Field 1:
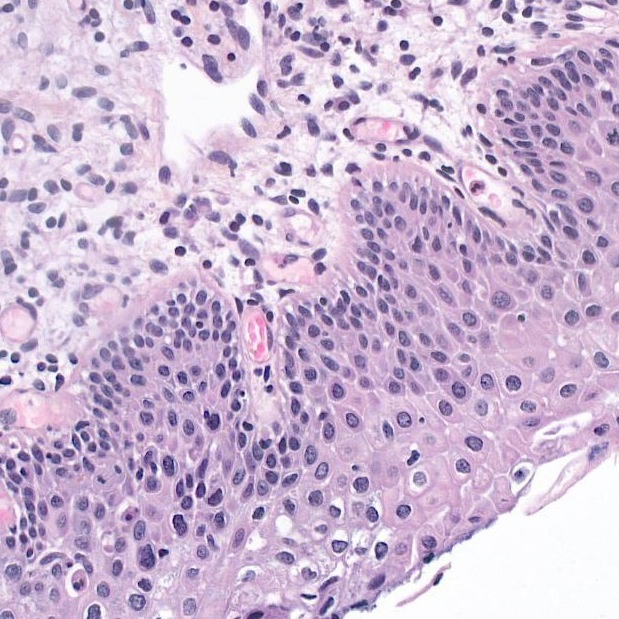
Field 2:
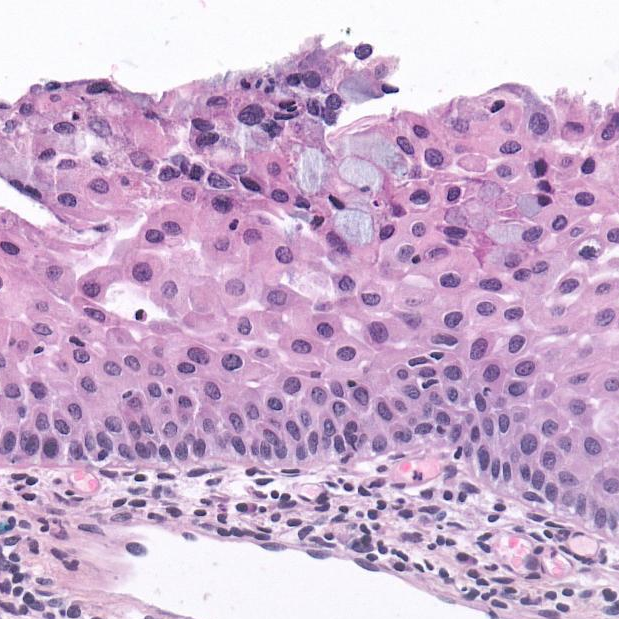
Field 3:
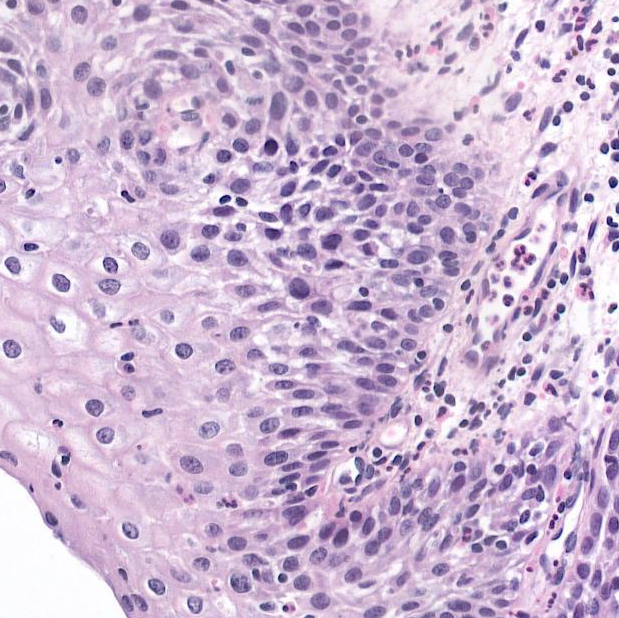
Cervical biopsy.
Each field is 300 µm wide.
Field 1: benign (normal or subnormal).
Field 2: benign (normal or subnormal).
Field 3: benign (normal or subnormal).